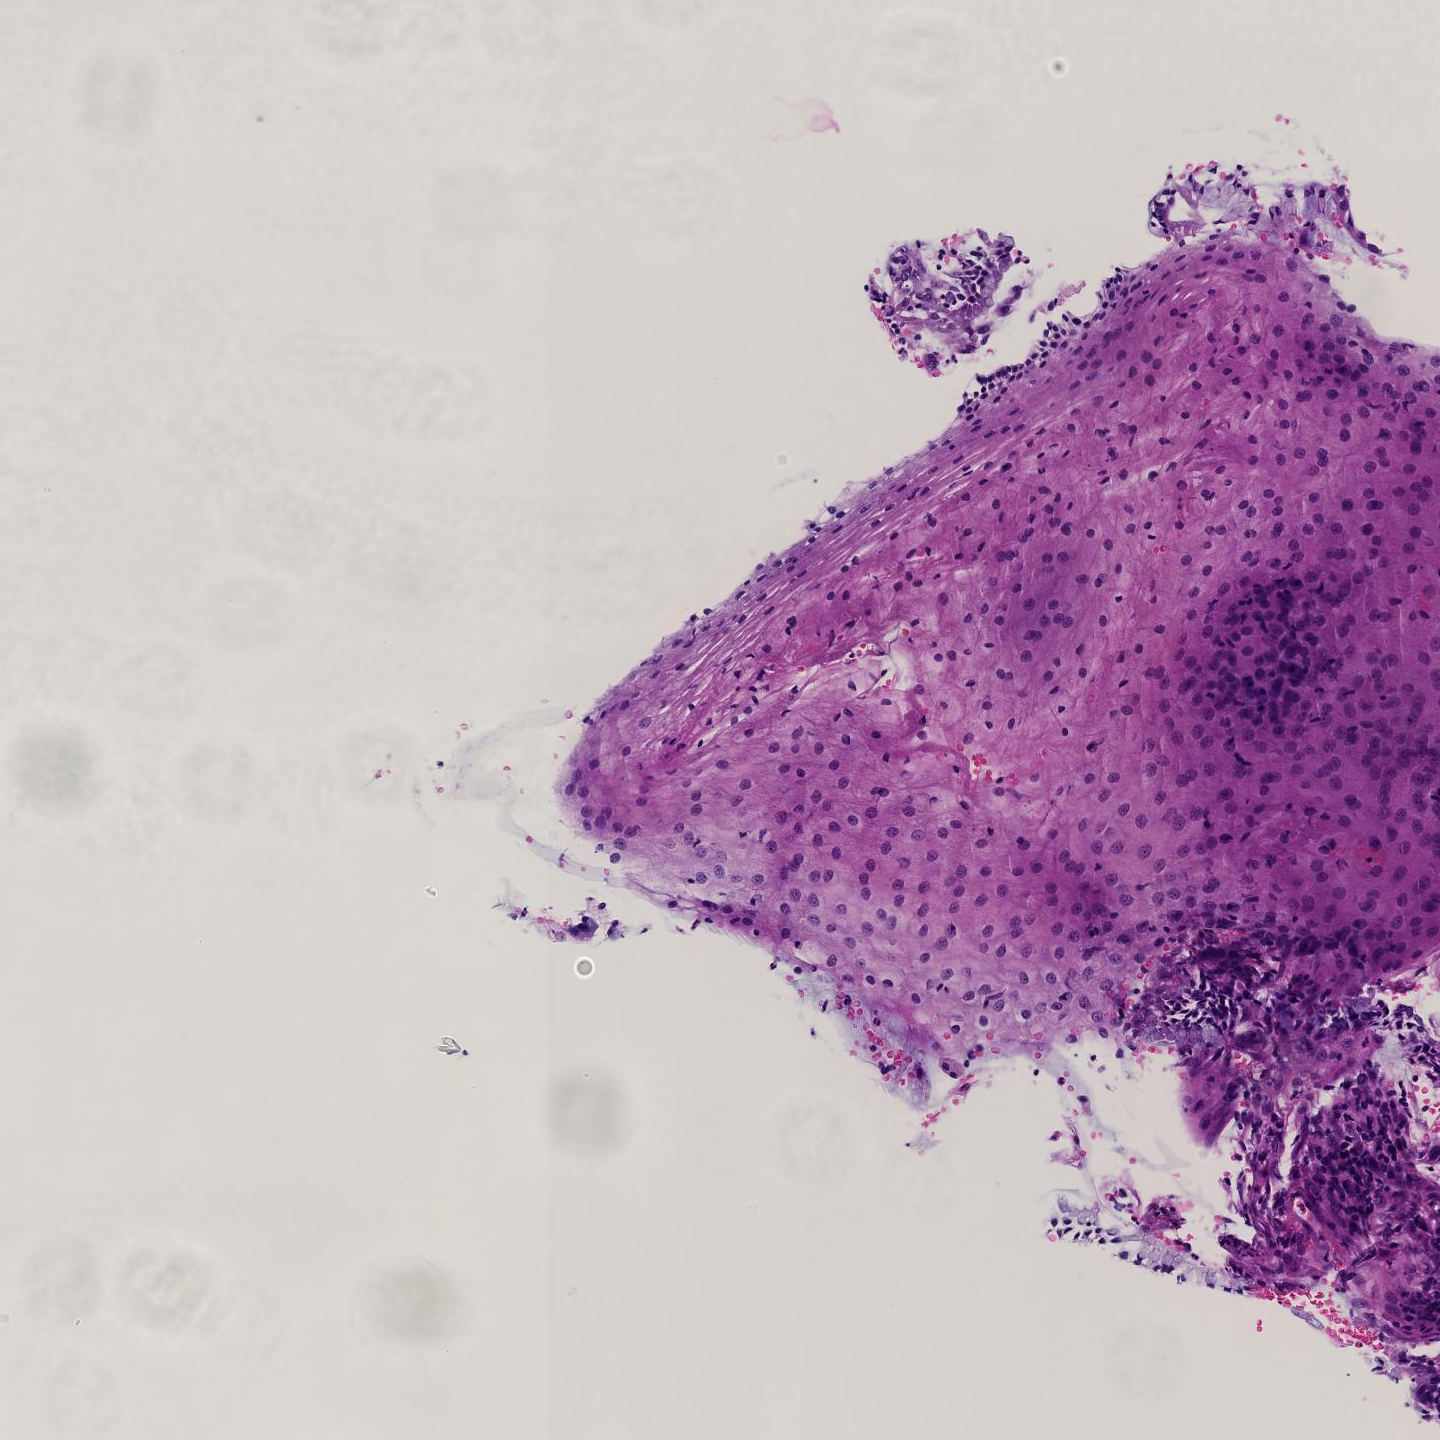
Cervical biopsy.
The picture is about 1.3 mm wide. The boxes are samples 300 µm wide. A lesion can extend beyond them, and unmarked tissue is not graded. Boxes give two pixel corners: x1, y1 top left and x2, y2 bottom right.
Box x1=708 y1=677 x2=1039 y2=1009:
Benign (normal or subnormal).